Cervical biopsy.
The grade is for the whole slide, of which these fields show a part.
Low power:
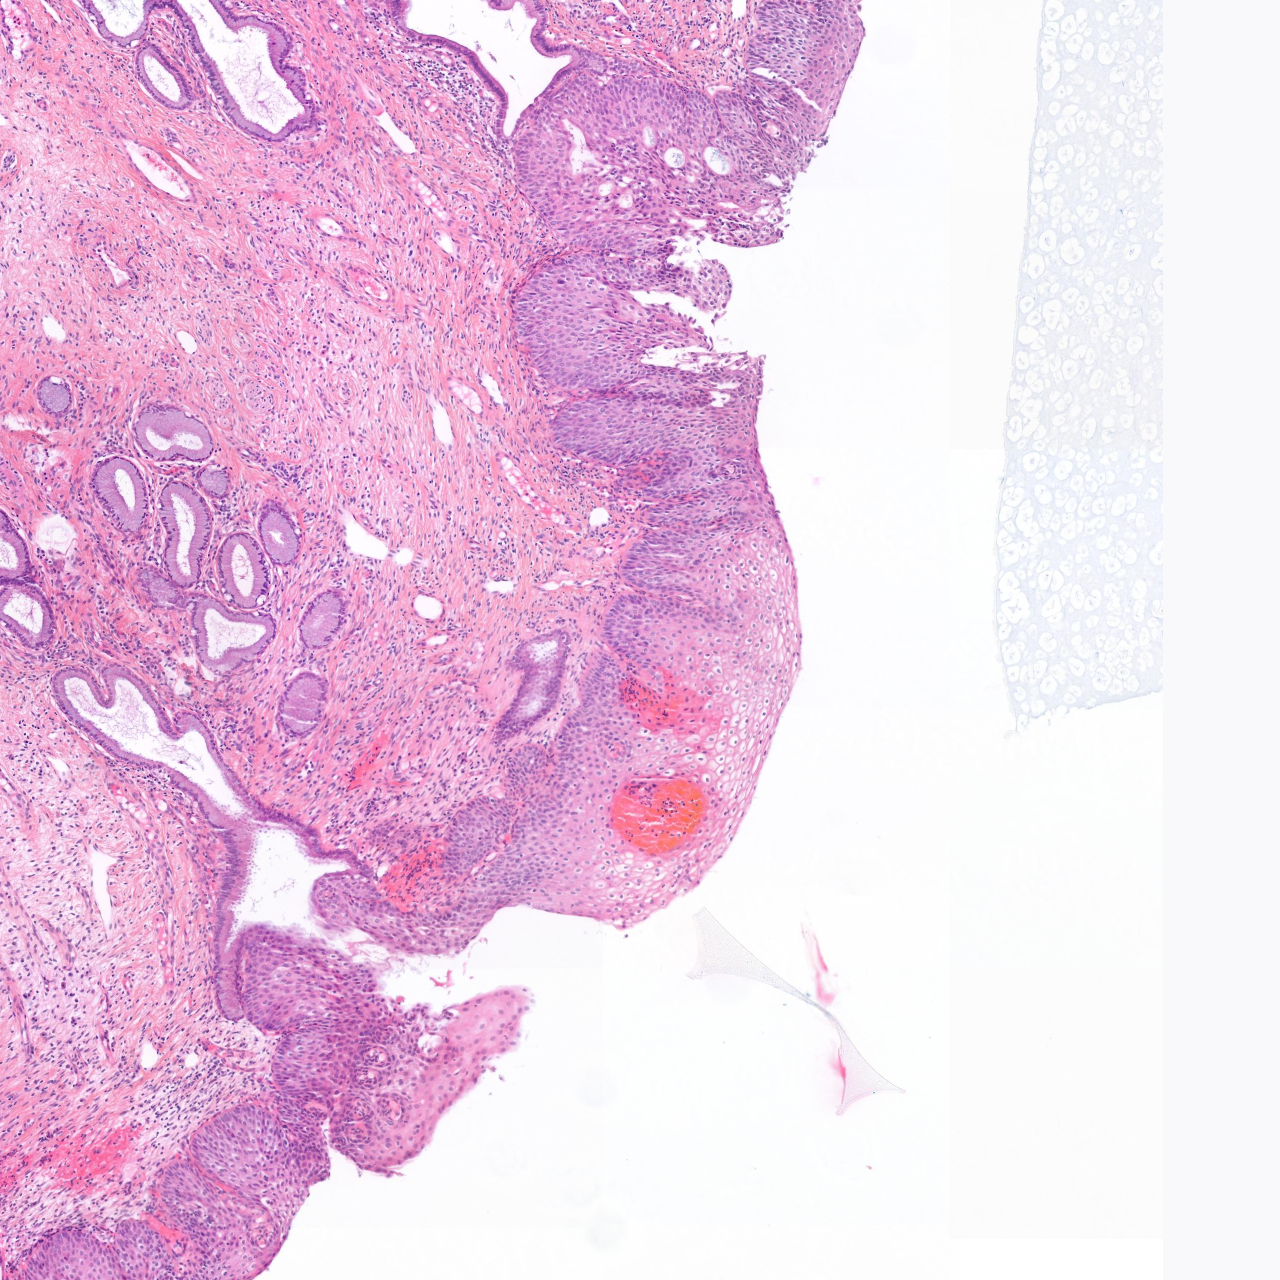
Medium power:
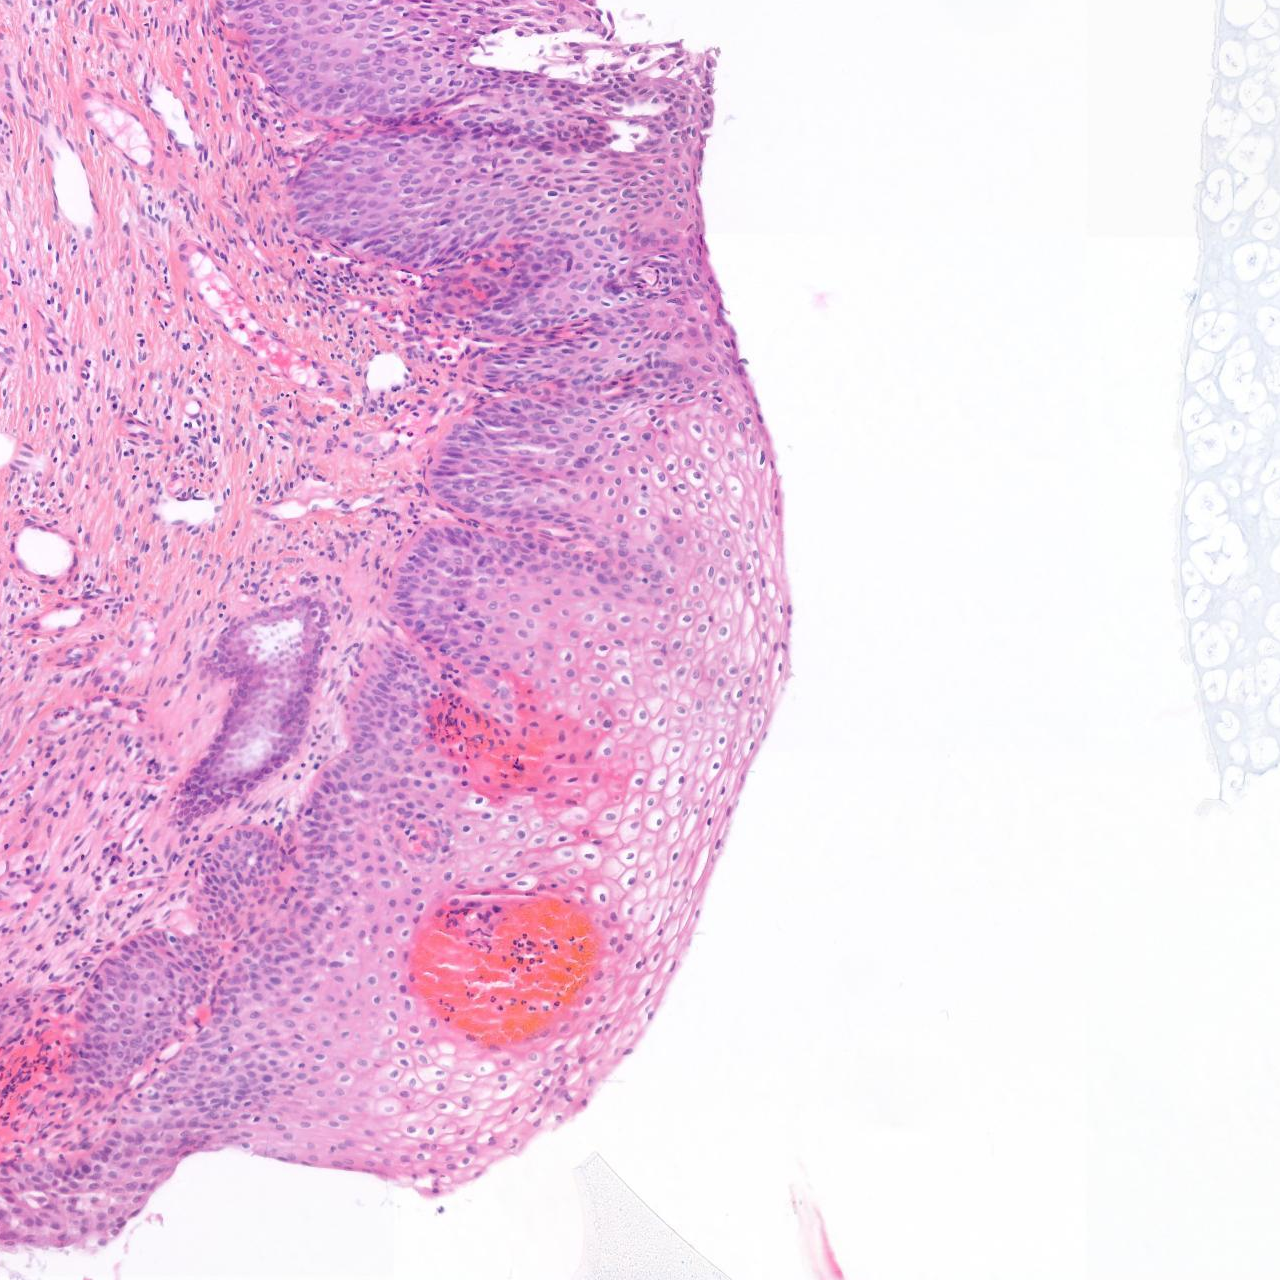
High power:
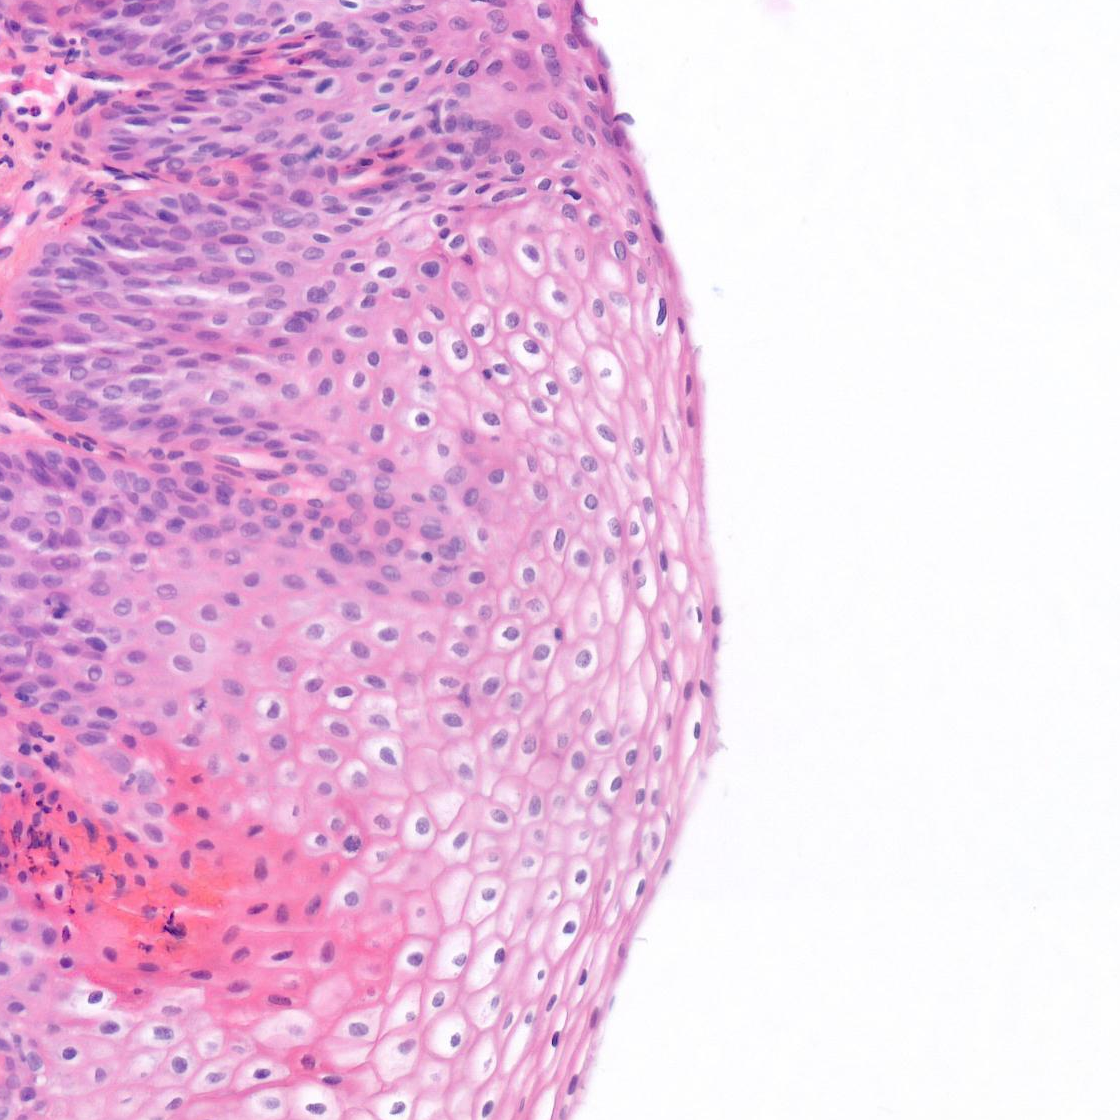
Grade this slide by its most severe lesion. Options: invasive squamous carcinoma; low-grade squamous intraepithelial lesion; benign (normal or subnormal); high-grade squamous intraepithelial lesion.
Low-grade squamous intraepithelial lesion.